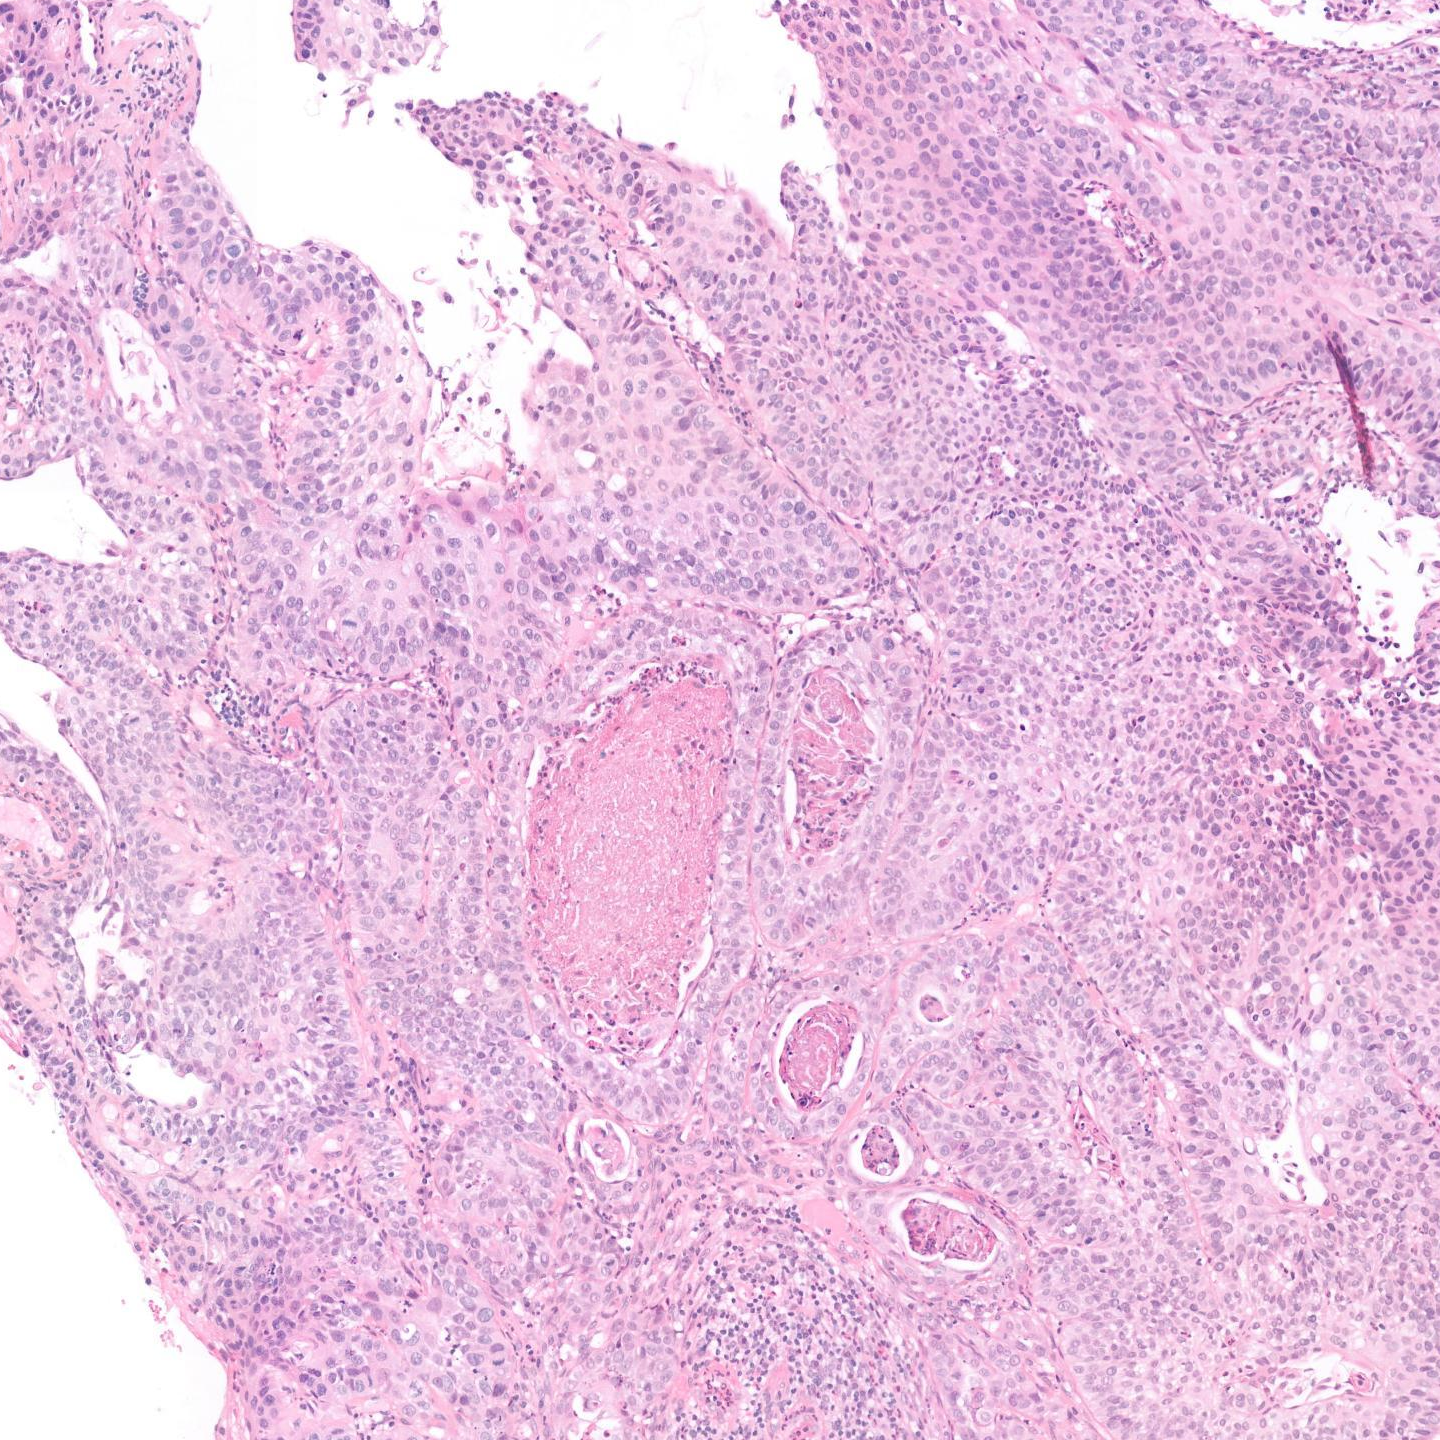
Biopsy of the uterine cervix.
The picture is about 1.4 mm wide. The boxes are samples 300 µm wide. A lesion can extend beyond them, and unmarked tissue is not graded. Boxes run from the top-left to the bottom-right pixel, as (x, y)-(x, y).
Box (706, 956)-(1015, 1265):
Invasive cancer (squamous carcinoma).
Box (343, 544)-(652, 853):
Invasive cancer (squamous carcinoma).